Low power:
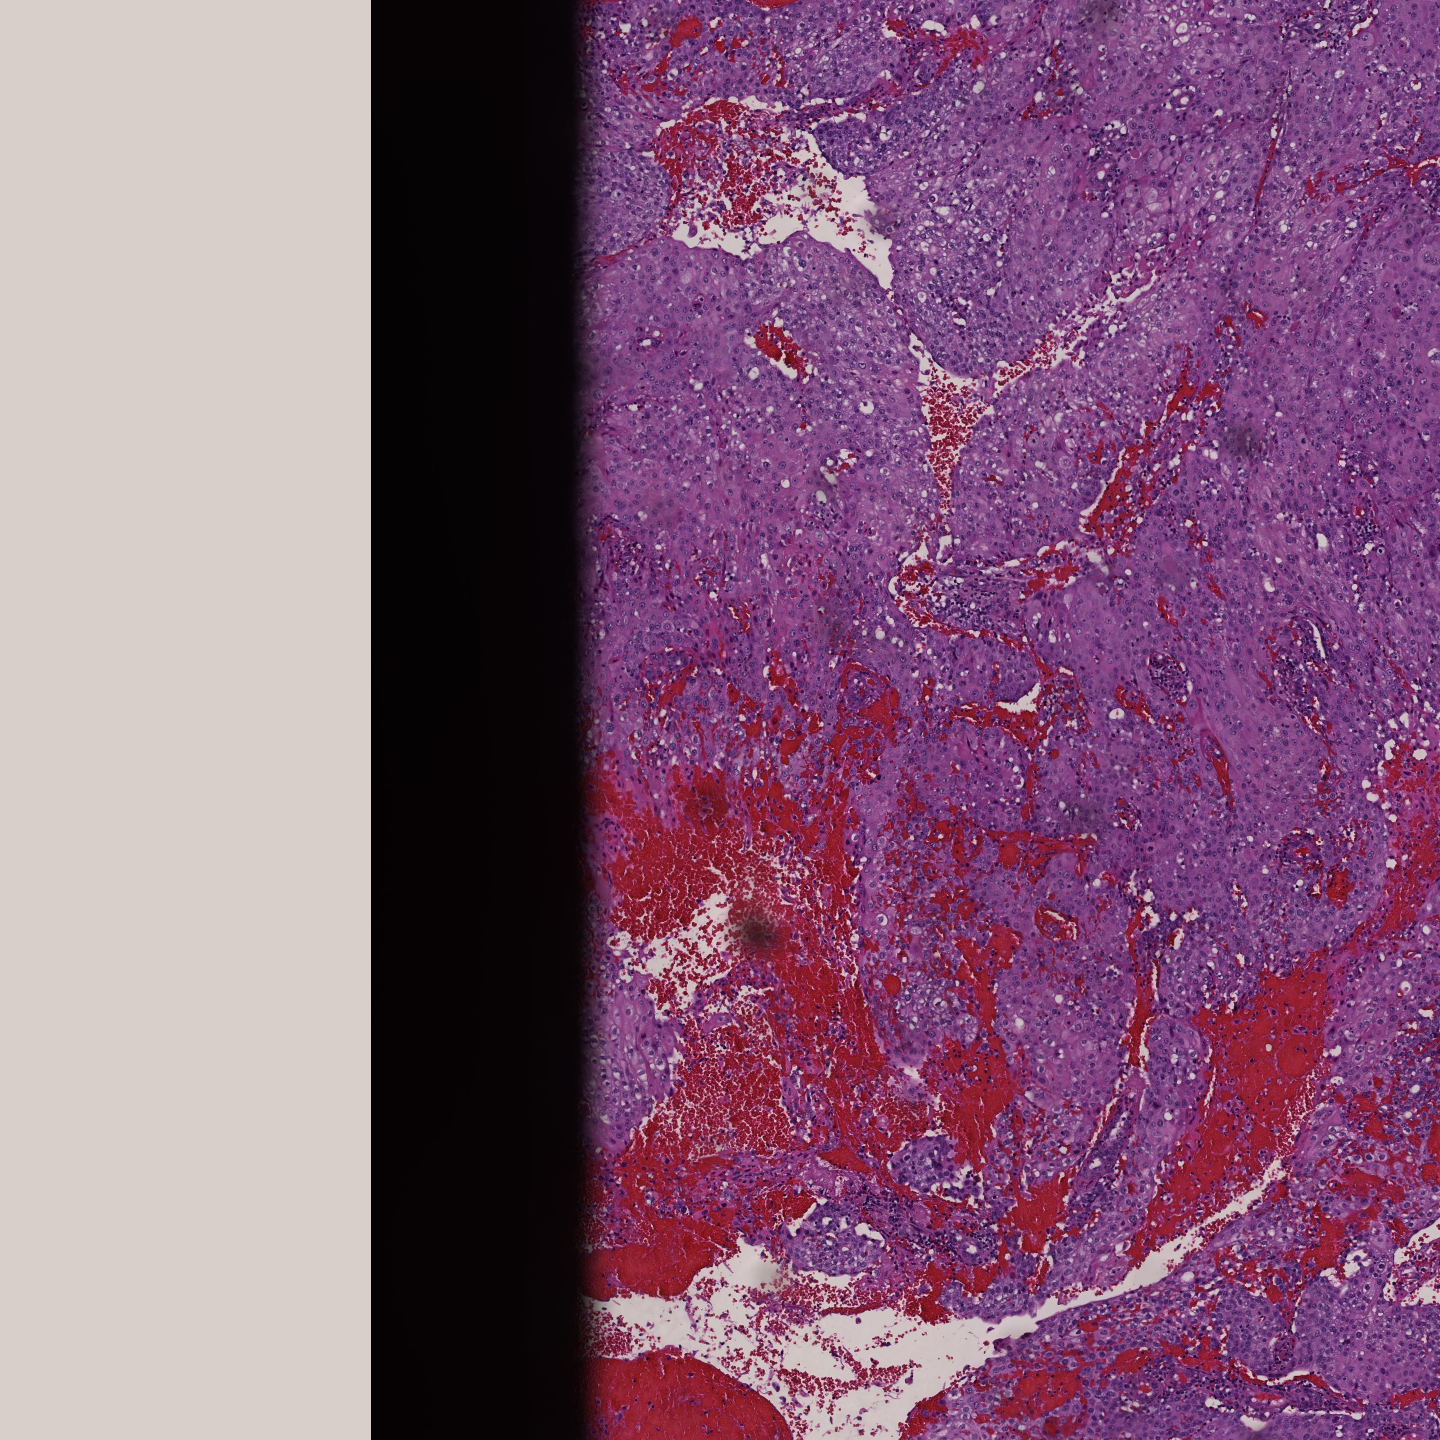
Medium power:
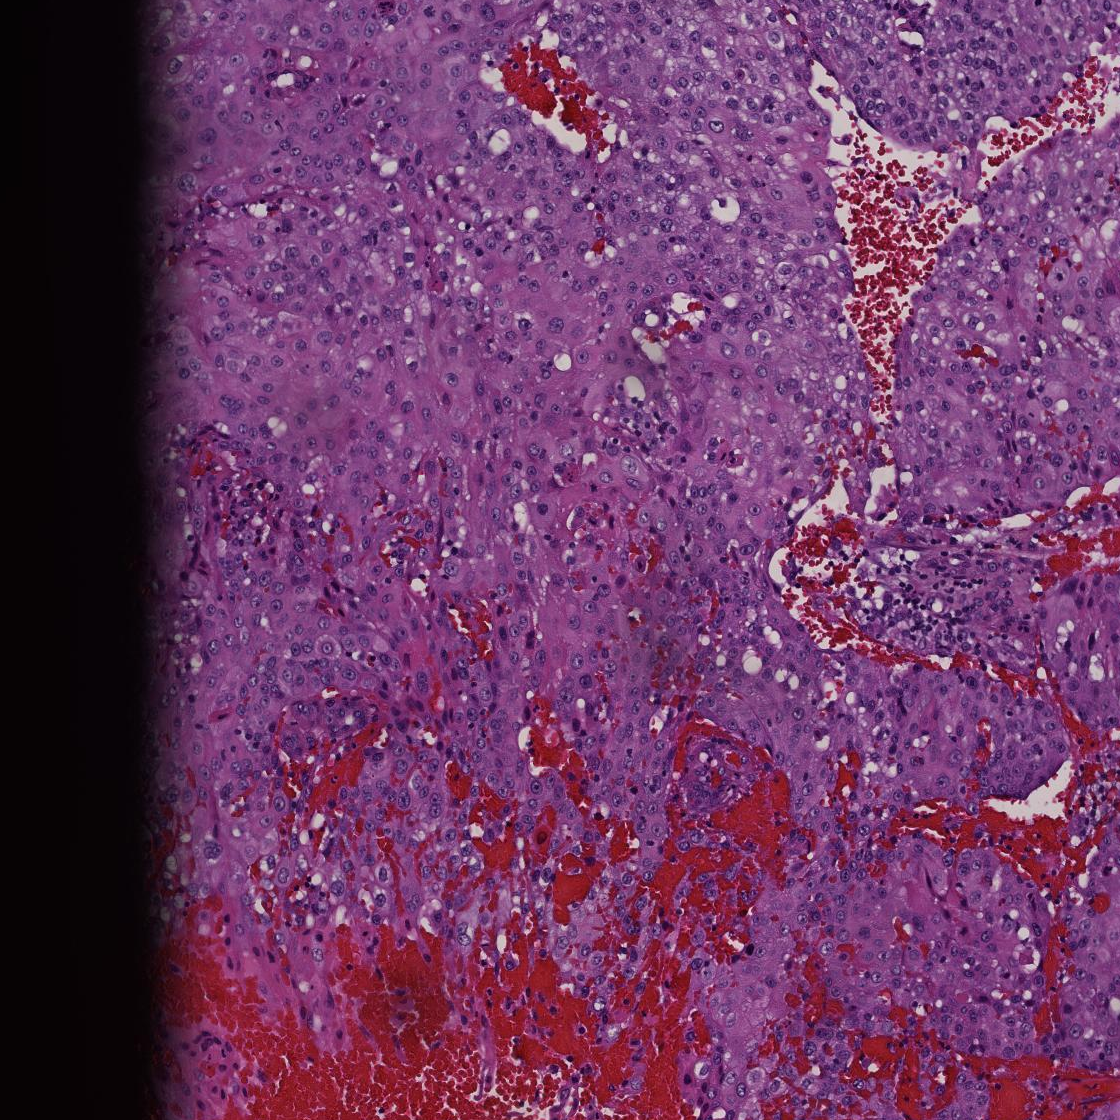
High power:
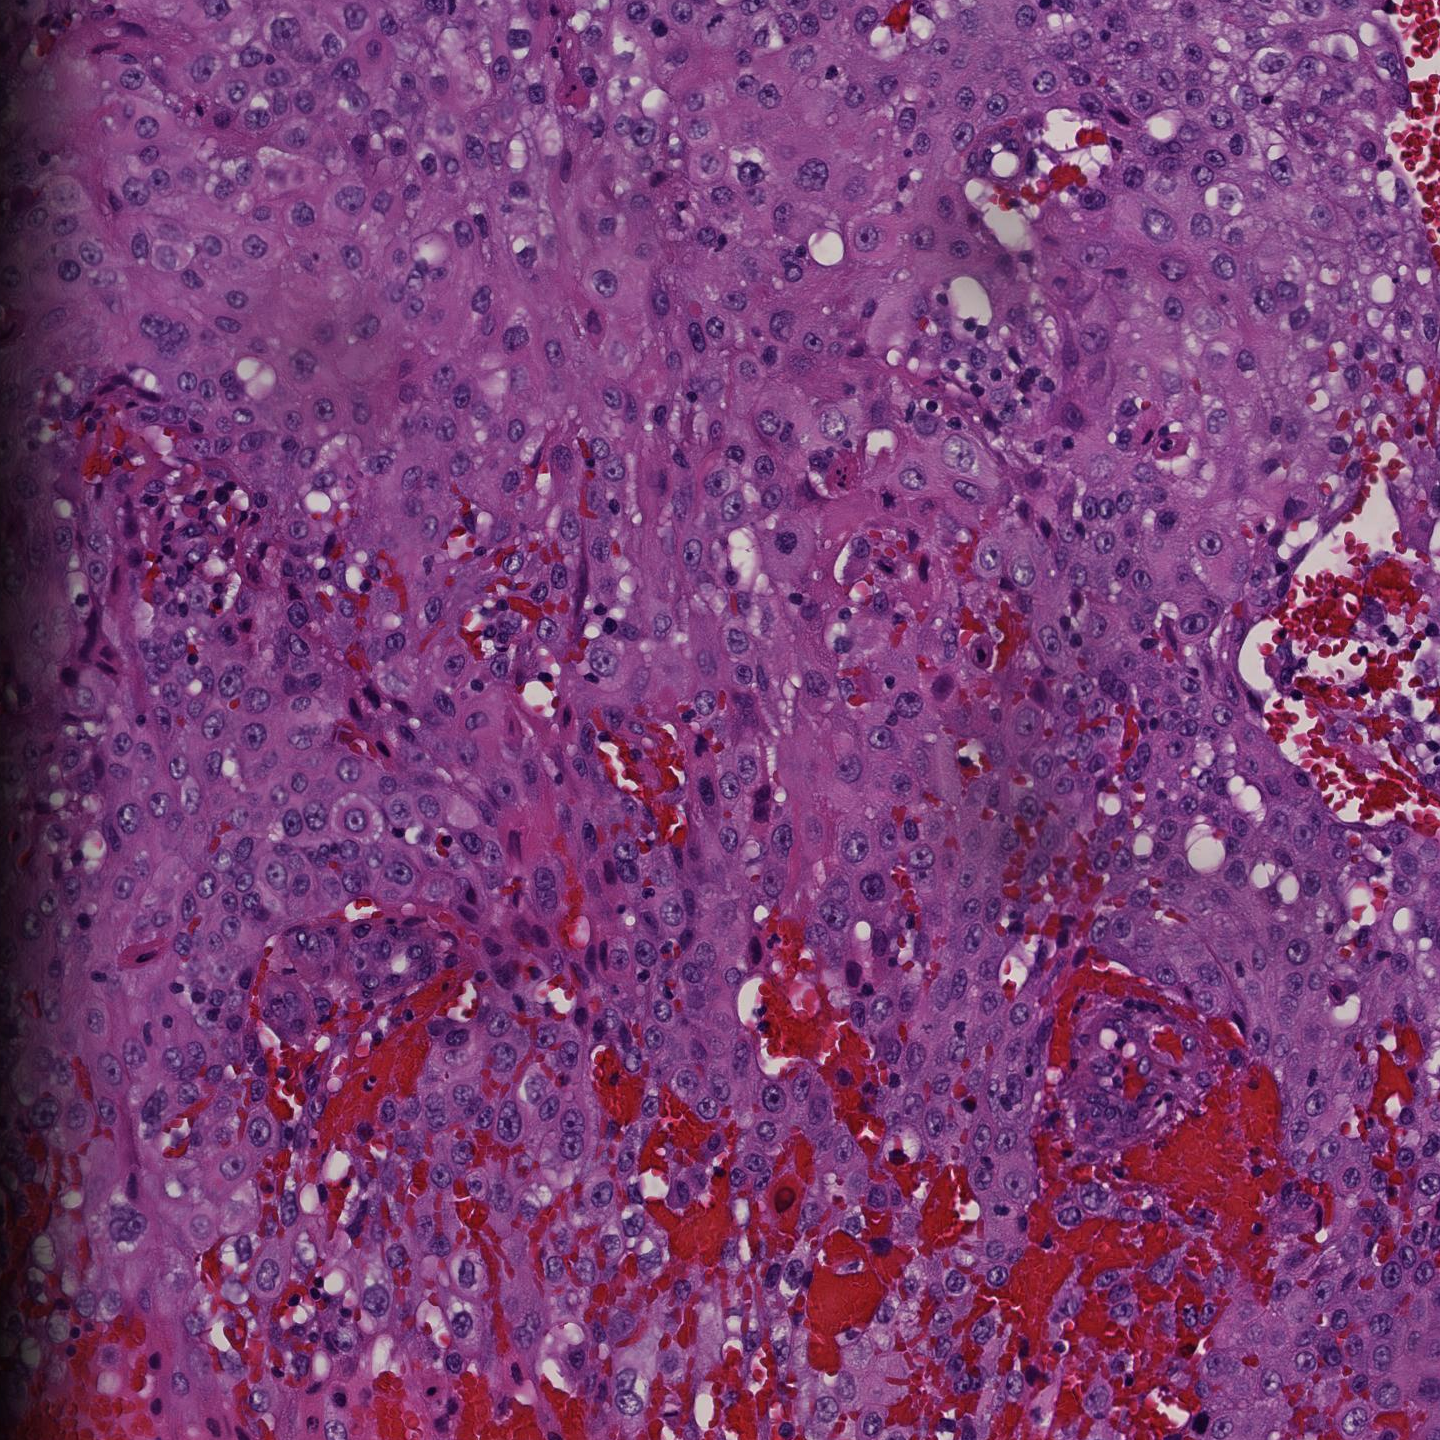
Cervical biopsy.
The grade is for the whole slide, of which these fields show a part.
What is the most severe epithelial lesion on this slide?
Most severe finding on the slide: invasive squamous carcinoma.